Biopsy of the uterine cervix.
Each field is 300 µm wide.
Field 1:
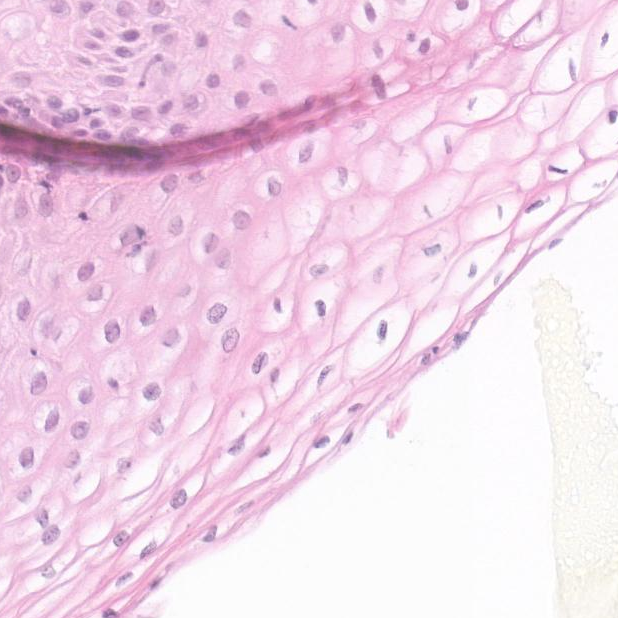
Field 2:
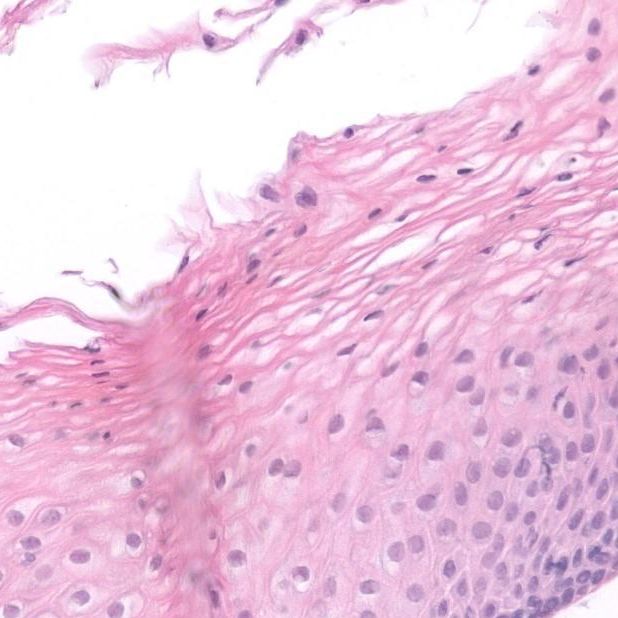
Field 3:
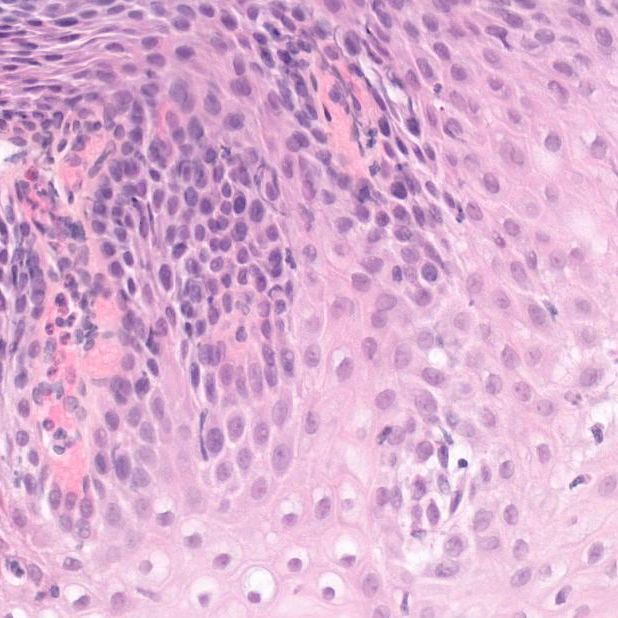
Field 1: benign.
Field 2: benign.
Field 3: benign.